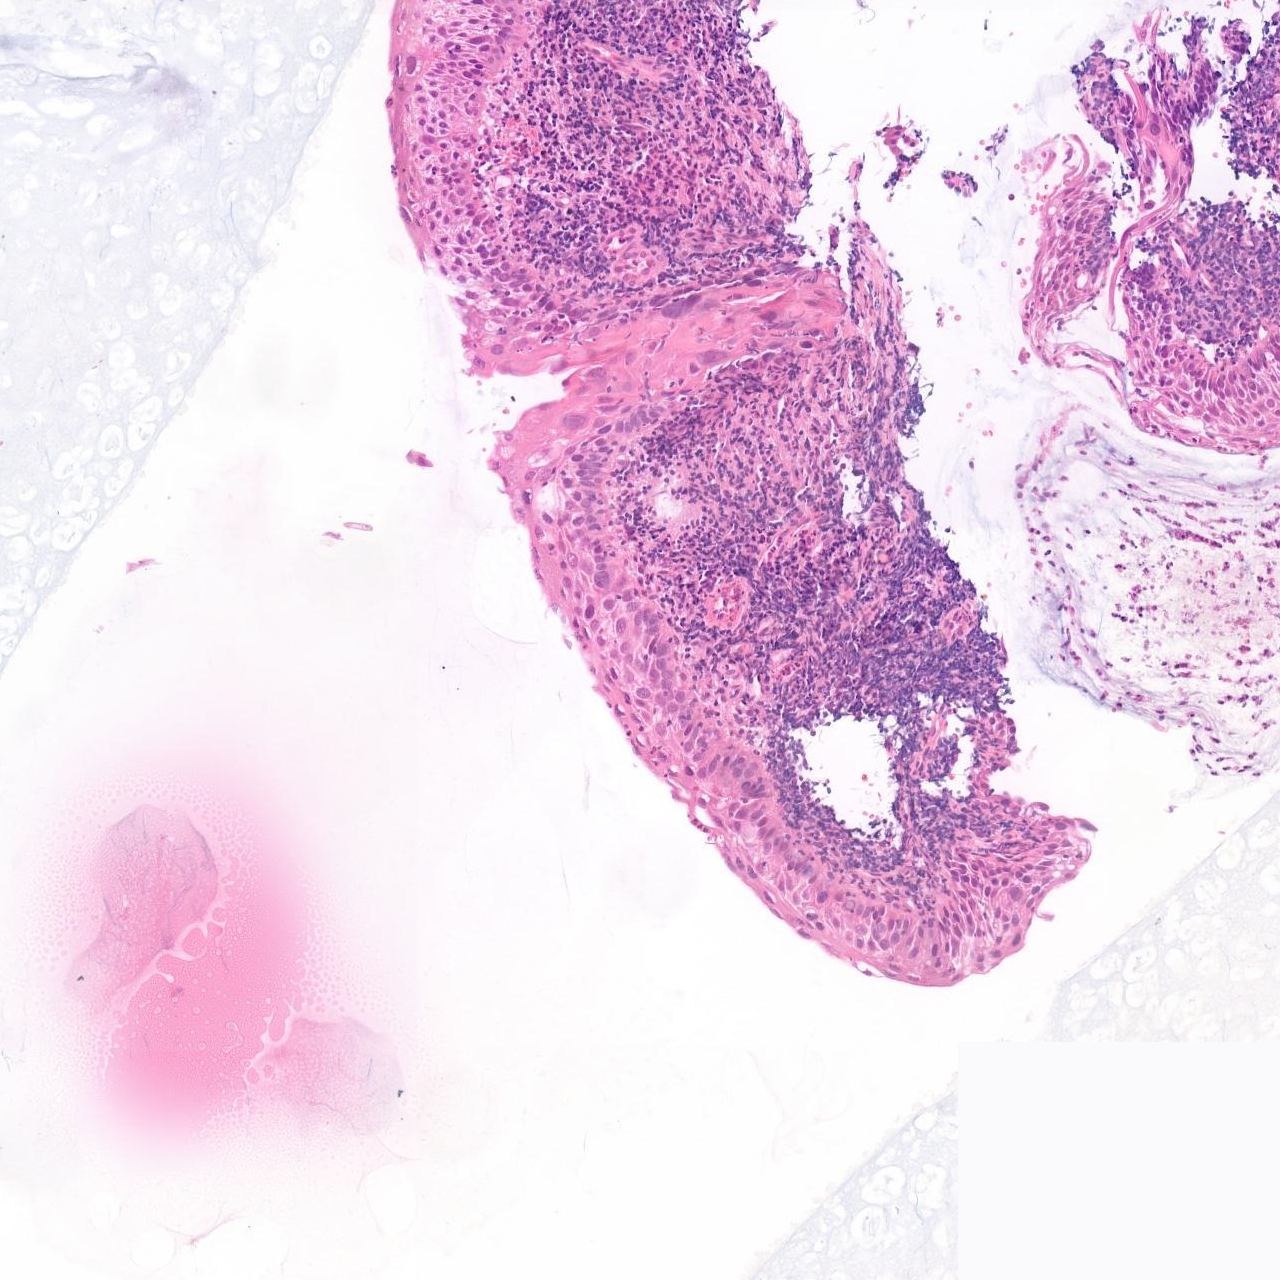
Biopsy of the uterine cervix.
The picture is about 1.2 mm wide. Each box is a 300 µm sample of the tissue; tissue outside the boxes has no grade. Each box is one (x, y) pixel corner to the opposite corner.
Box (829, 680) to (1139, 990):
LSIL (low-grade squamous intraepithelial lesion).
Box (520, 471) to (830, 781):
LSIL (low-grade squamous intraepithelial lesion).
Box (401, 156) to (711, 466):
LSIL (low-grade squamous intraepithelial lesion).